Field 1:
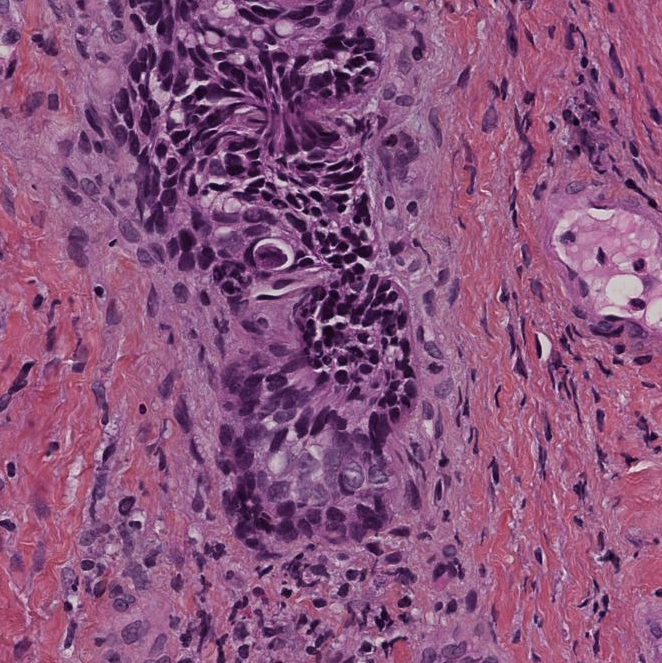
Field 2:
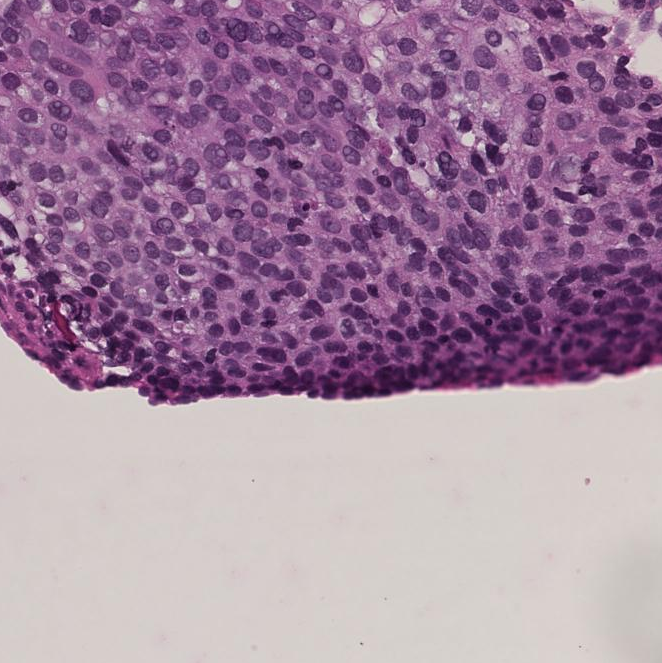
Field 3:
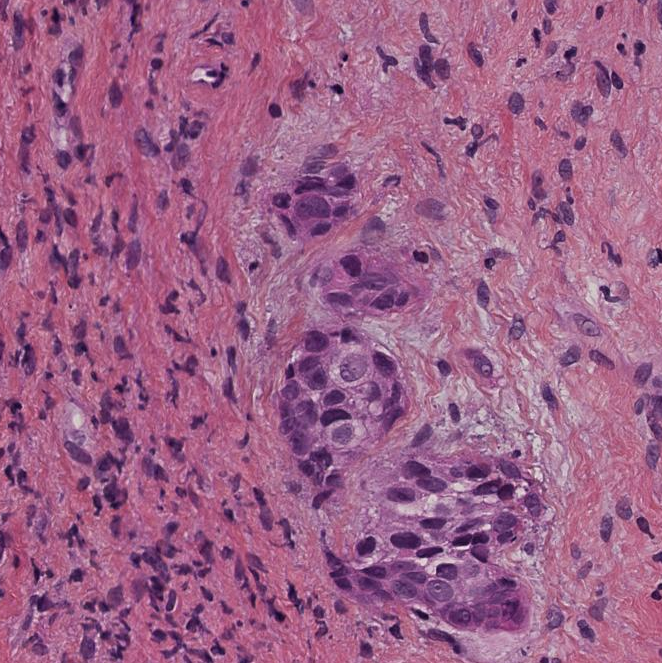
Cervical biopsy.
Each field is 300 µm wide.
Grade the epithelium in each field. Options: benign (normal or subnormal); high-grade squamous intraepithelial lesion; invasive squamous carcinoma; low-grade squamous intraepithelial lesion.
Field 1: invasive squamous carcinoma.
Field 2: high-grade squamous intraepithelial lesion.
Field 3: invasive squamous carcinoma.